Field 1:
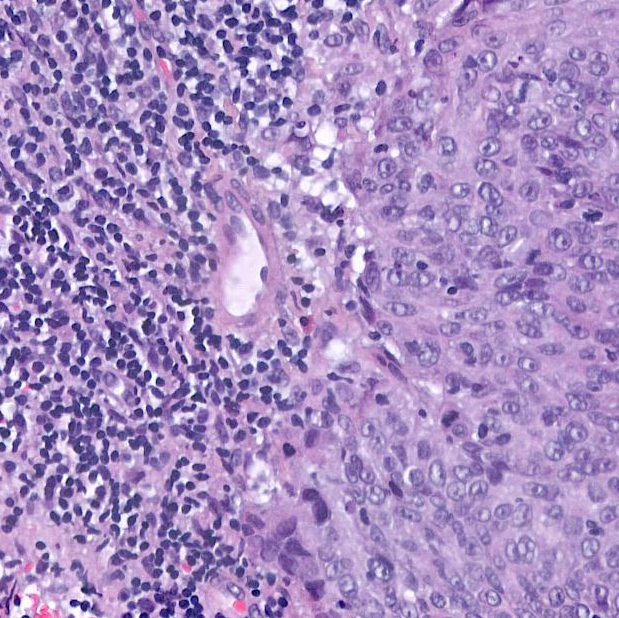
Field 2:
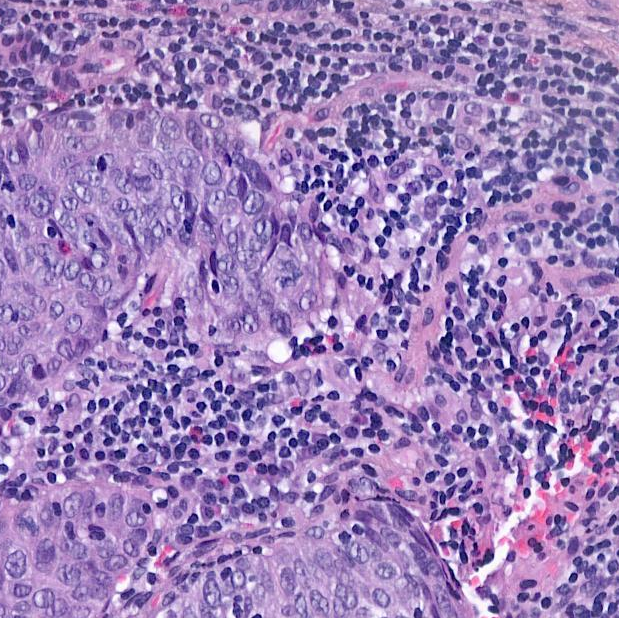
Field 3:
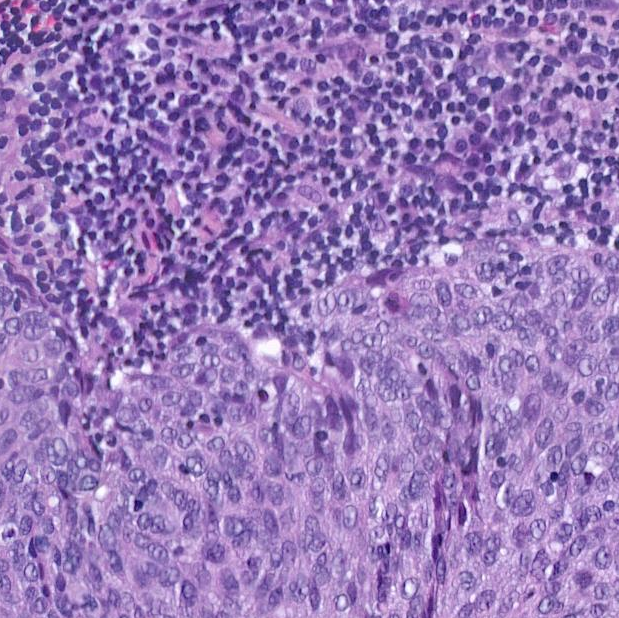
Cervical biopsy.
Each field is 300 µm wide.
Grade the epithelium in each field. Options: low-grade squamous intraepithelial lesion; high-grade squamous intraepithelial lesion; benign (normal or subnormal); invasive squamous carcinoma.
Field 1: invasive squamous carcinoma.
Field 2: invasive squamous carcinoma.
Field 3: invasive squamous carcinoma.